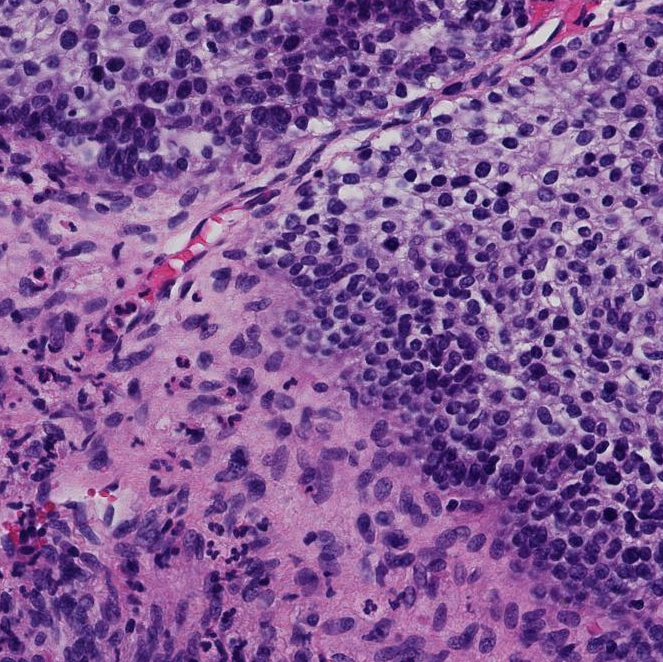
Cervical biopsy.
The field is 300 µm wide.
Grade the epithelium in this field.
Benign.